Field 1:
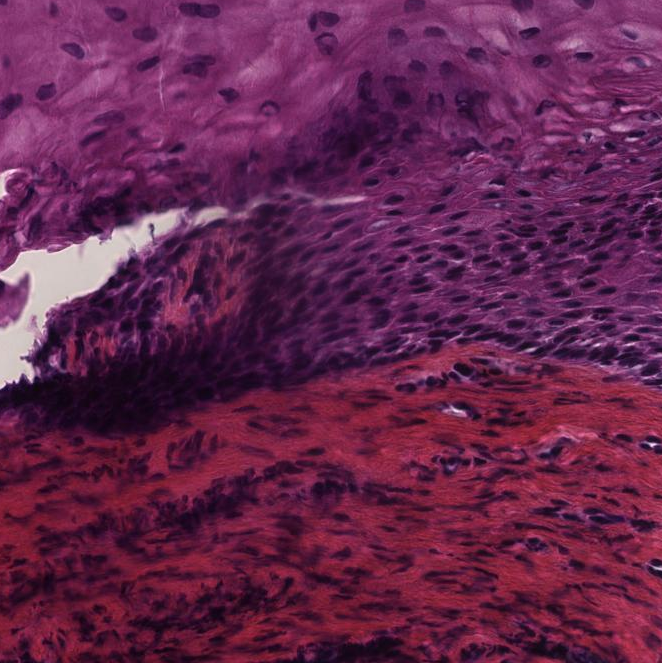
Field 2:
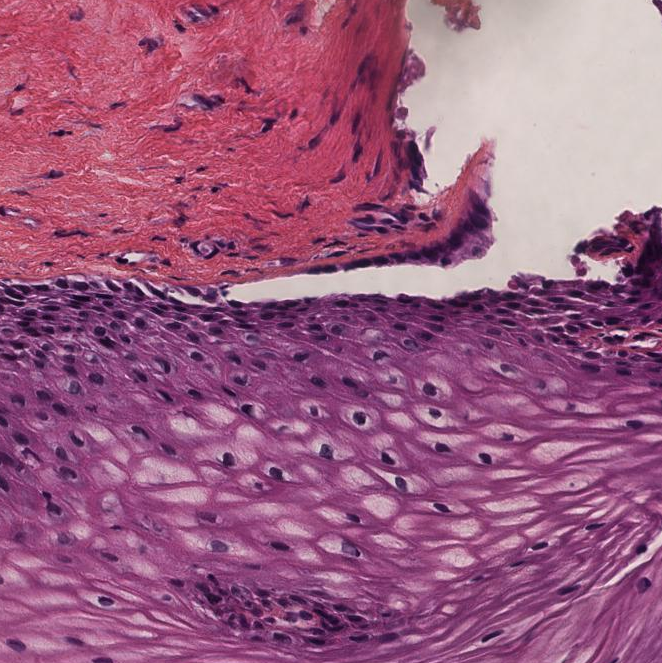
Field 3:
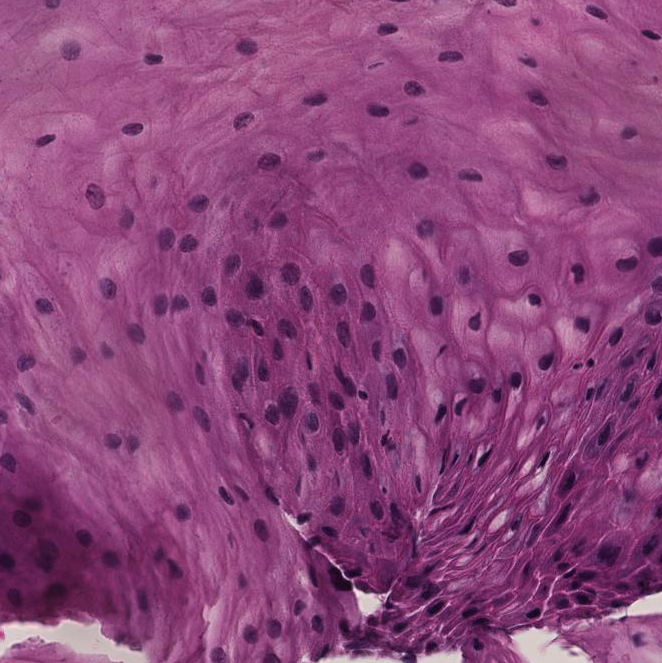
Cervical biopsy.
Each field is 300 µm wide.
Field 1: benign (normal or subnormal).
Field 2: benign (normal or subnormal).
Field 3: benign (normal or subnormal).